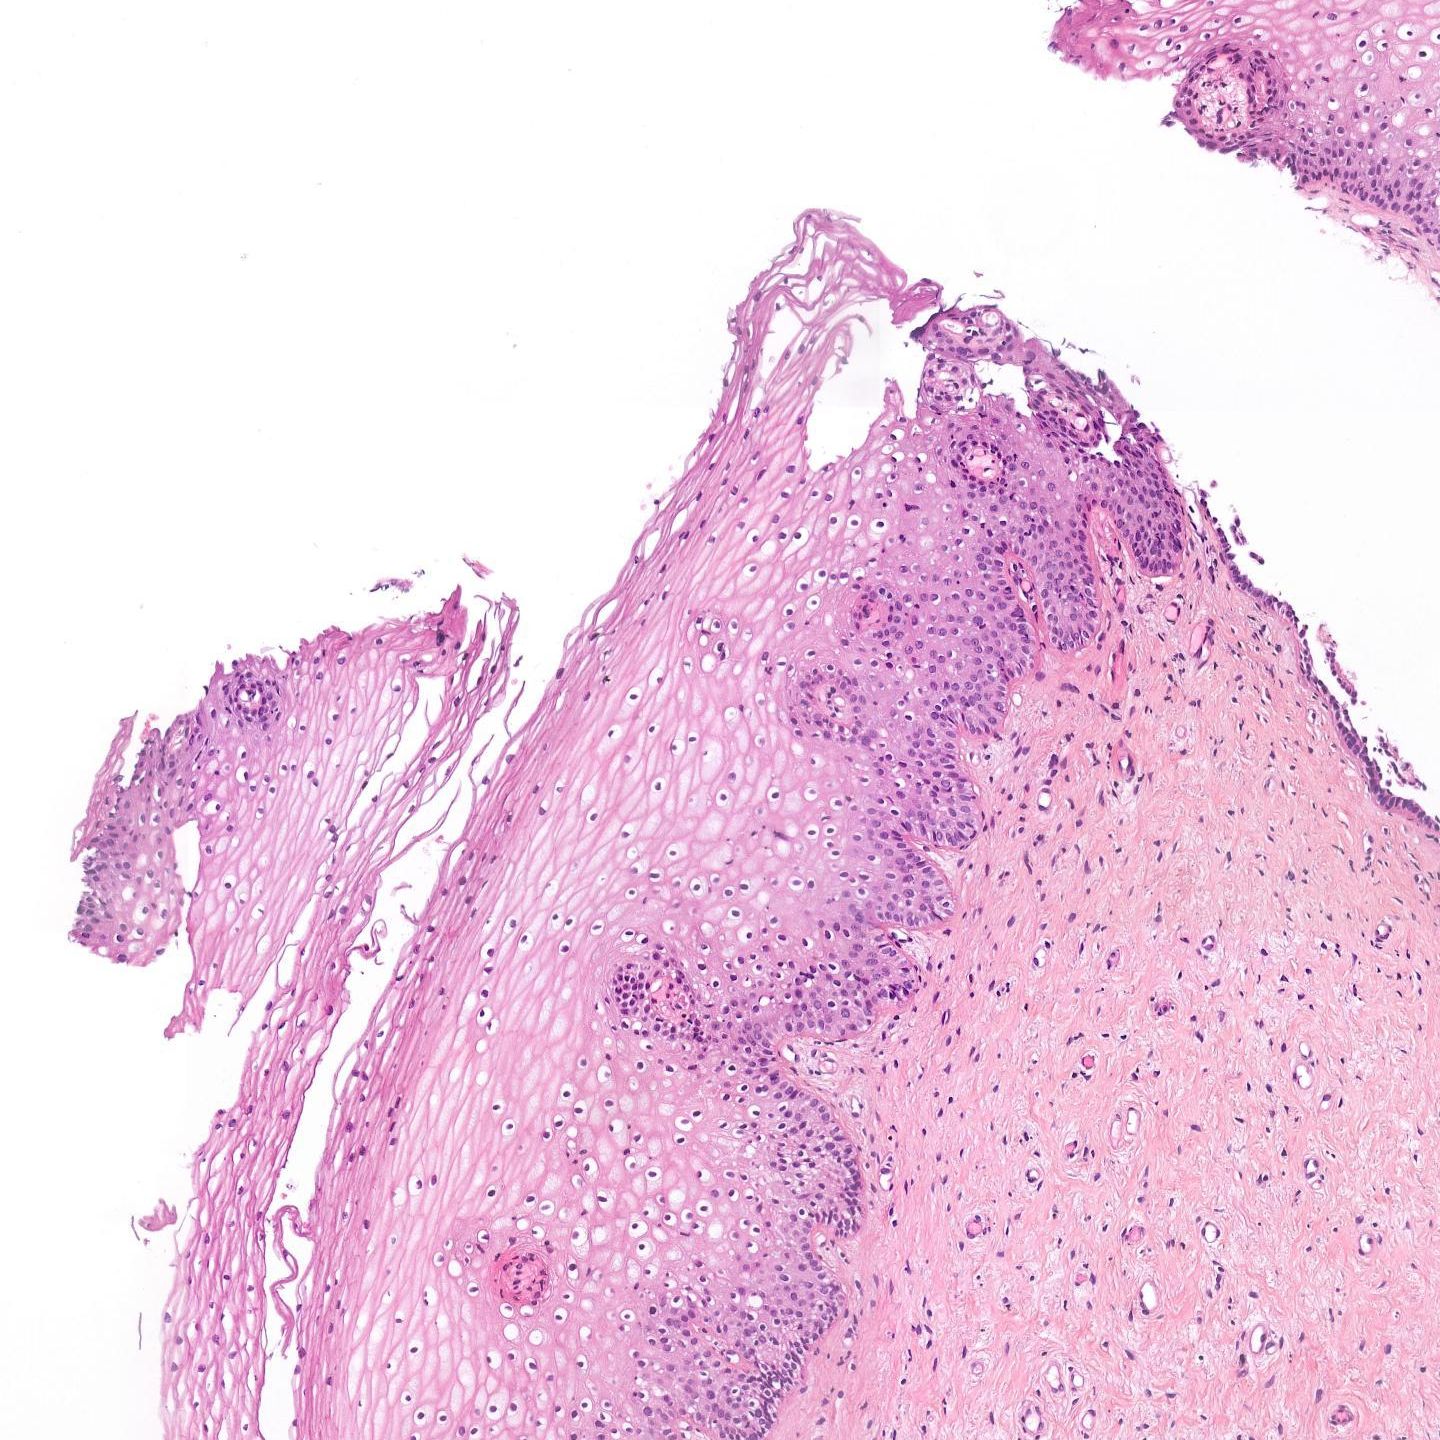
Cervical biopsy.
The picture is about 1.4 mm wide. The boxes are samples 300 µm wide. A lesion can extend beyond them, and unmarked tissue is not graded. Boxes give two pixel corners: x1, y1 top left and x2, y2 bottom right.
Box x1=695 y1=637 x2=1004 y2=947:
Benign.
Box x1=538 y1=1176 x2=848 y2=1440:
Benign.